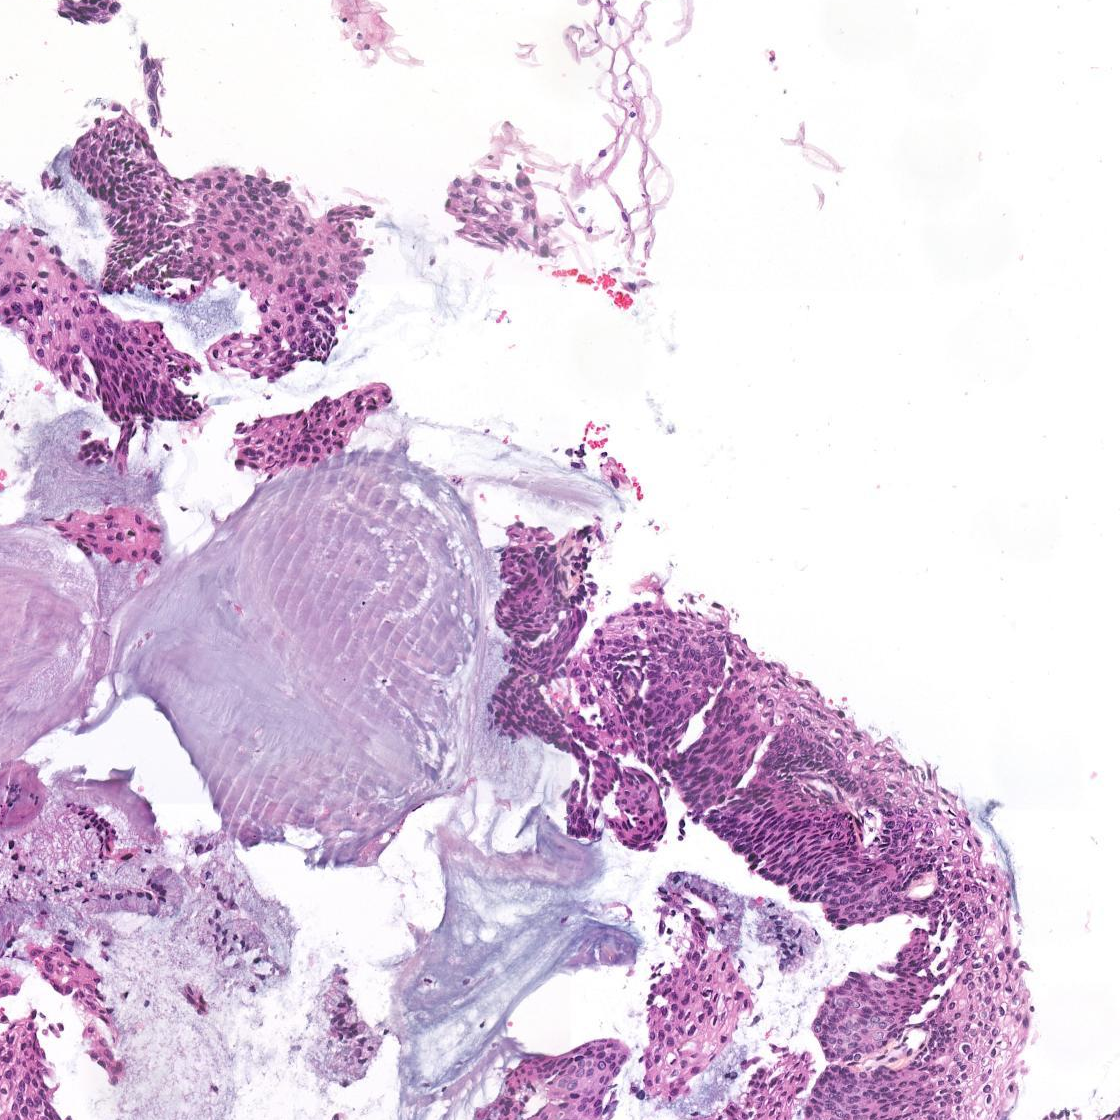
Biopsy of the uterine cervix.
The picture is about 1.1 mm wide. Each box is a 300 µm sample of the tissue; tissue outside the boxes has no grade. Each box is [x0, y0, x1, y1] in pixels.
HSIL (high-grade squamous intraepithelial lesion): [560, 673, 869, 983]